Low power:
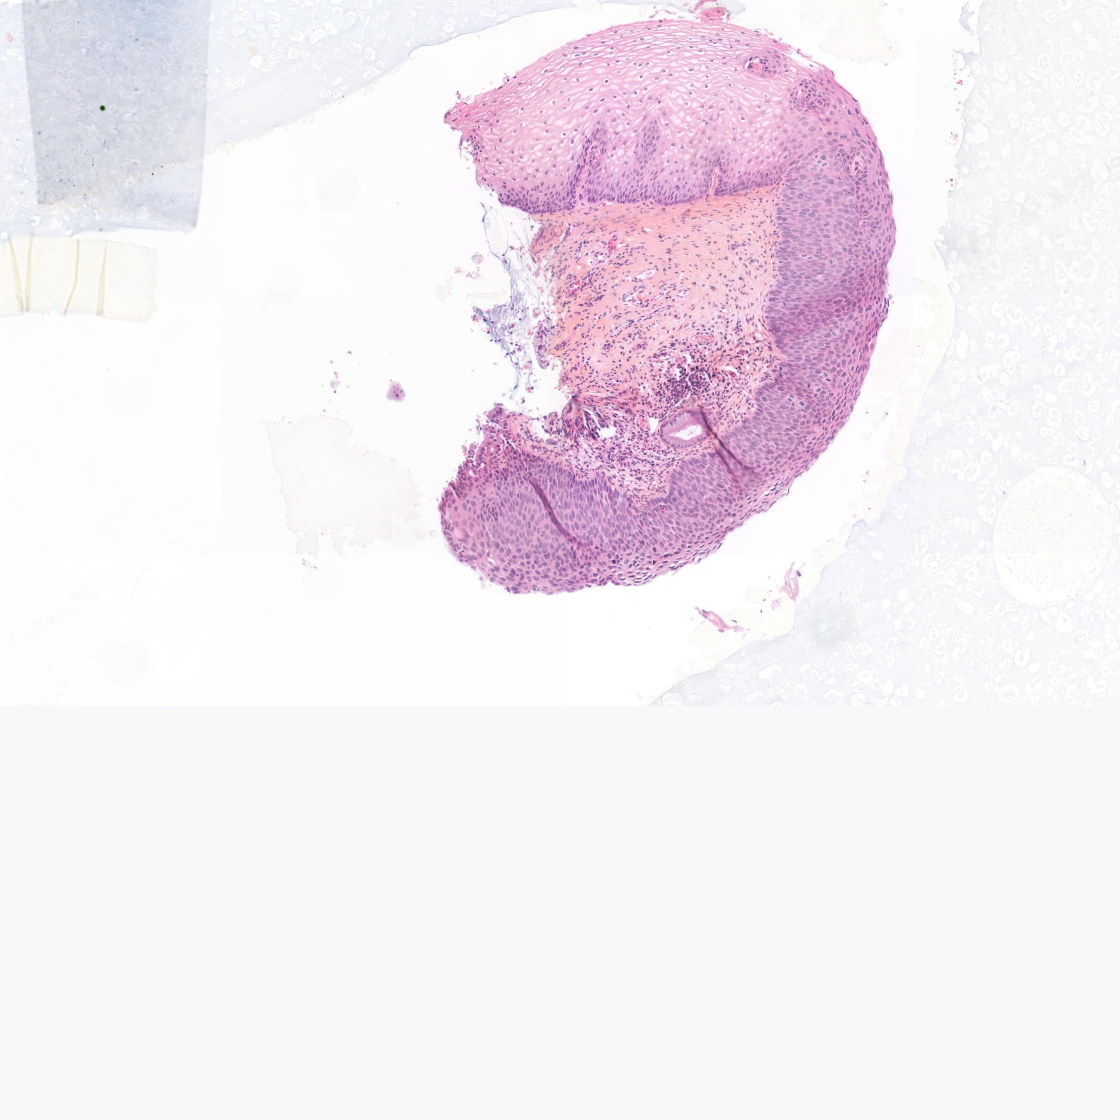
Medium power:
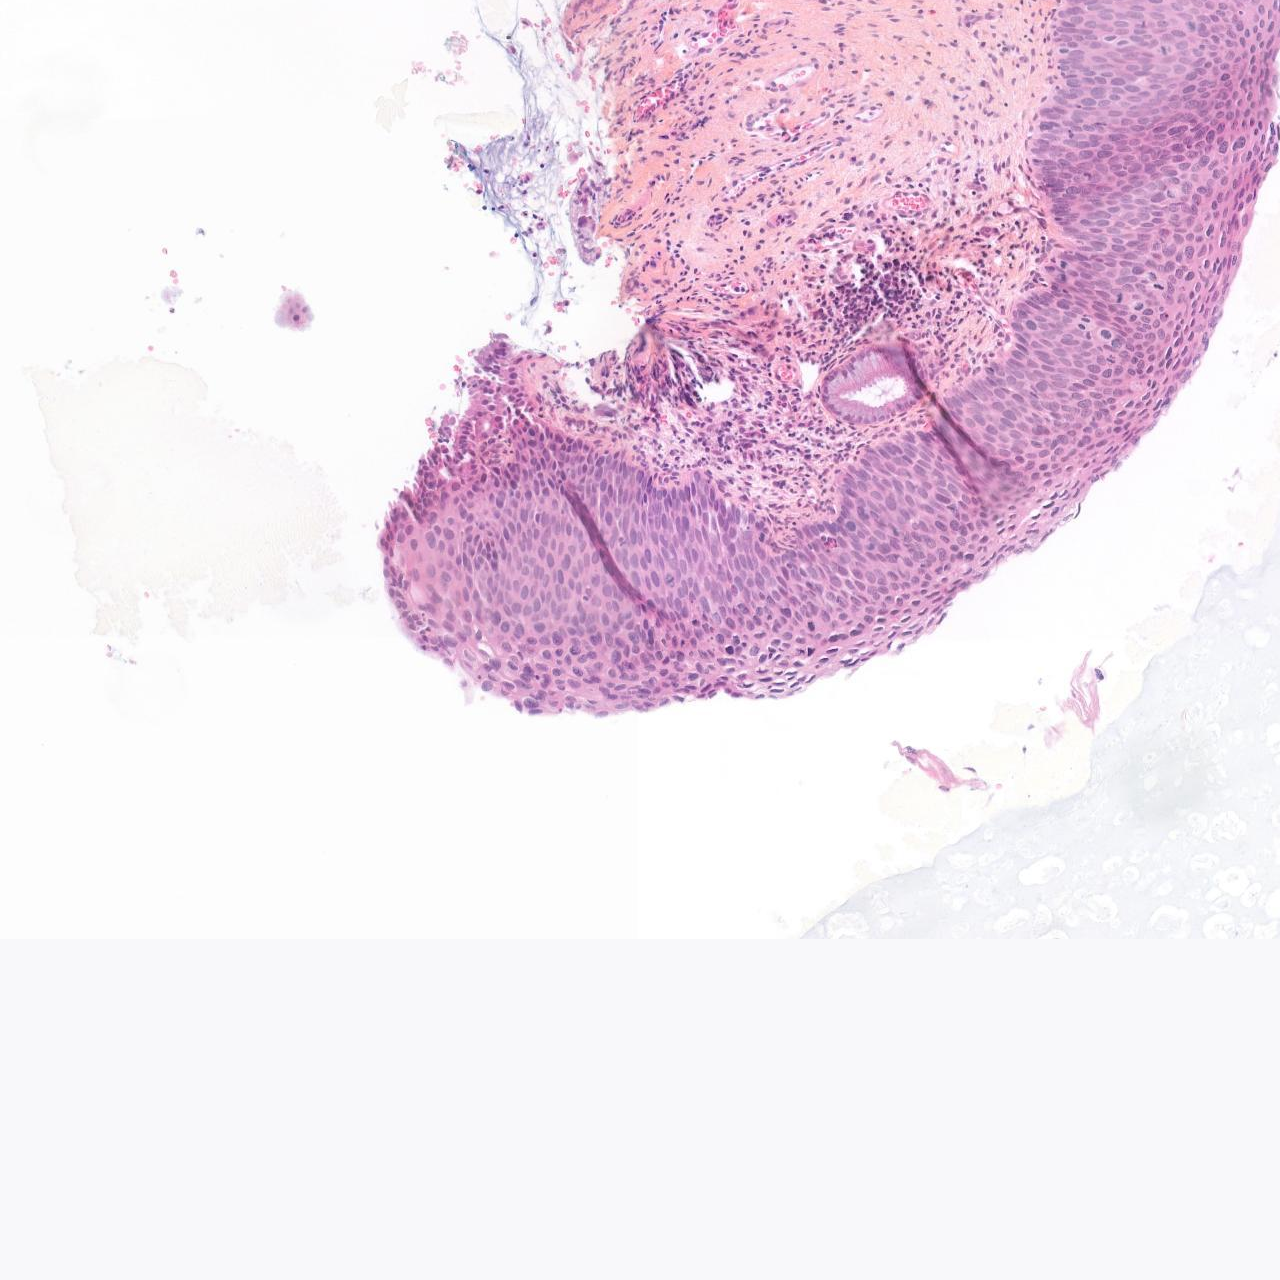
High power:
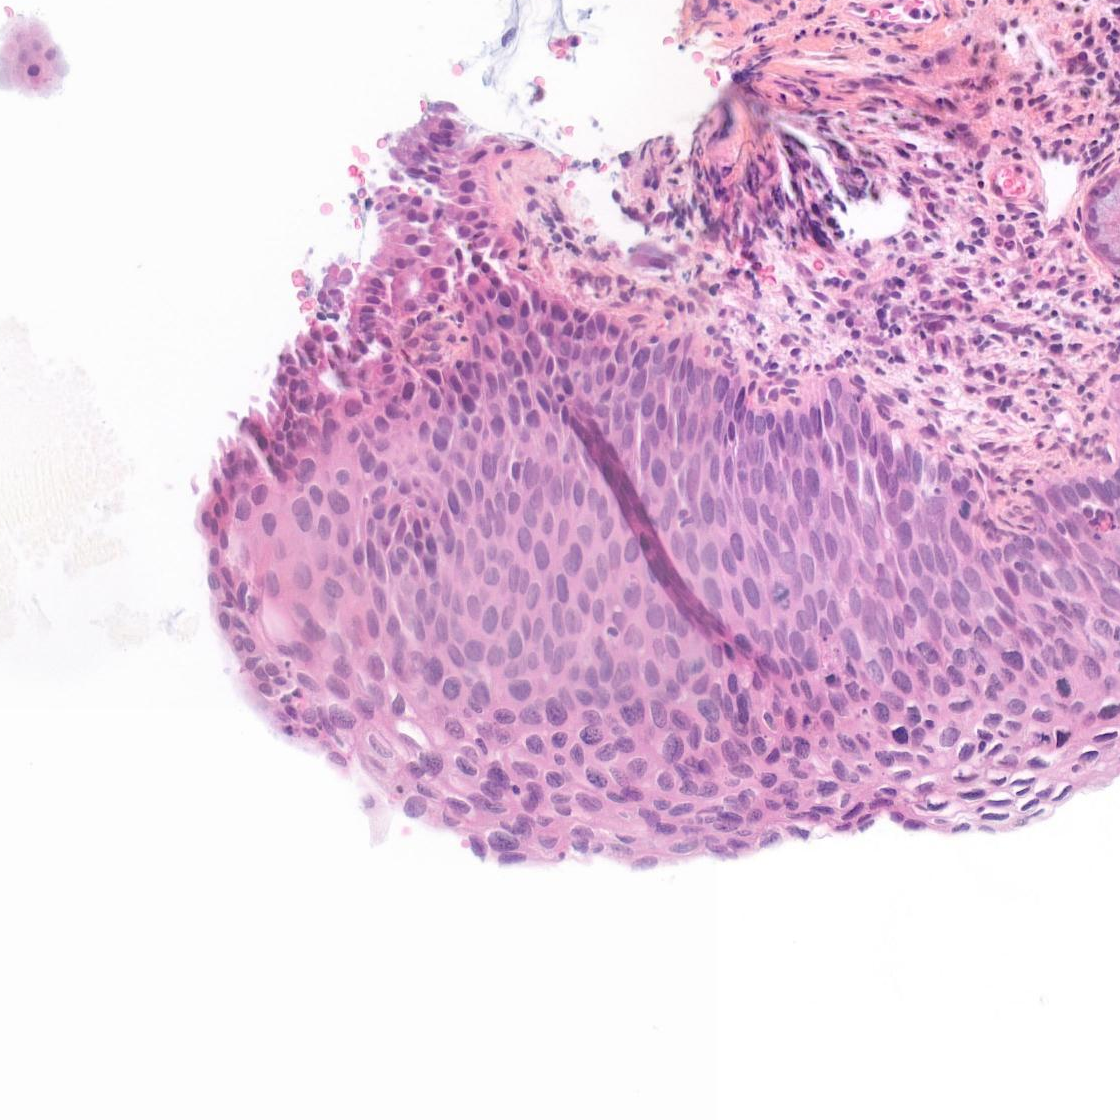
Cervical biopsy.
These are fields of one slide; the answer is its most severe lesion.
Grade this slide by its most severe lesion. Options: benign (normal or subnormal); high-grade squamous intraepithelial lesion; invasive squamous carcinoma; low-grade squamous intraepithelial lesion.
High-grade squamous intraepithelial lesion.